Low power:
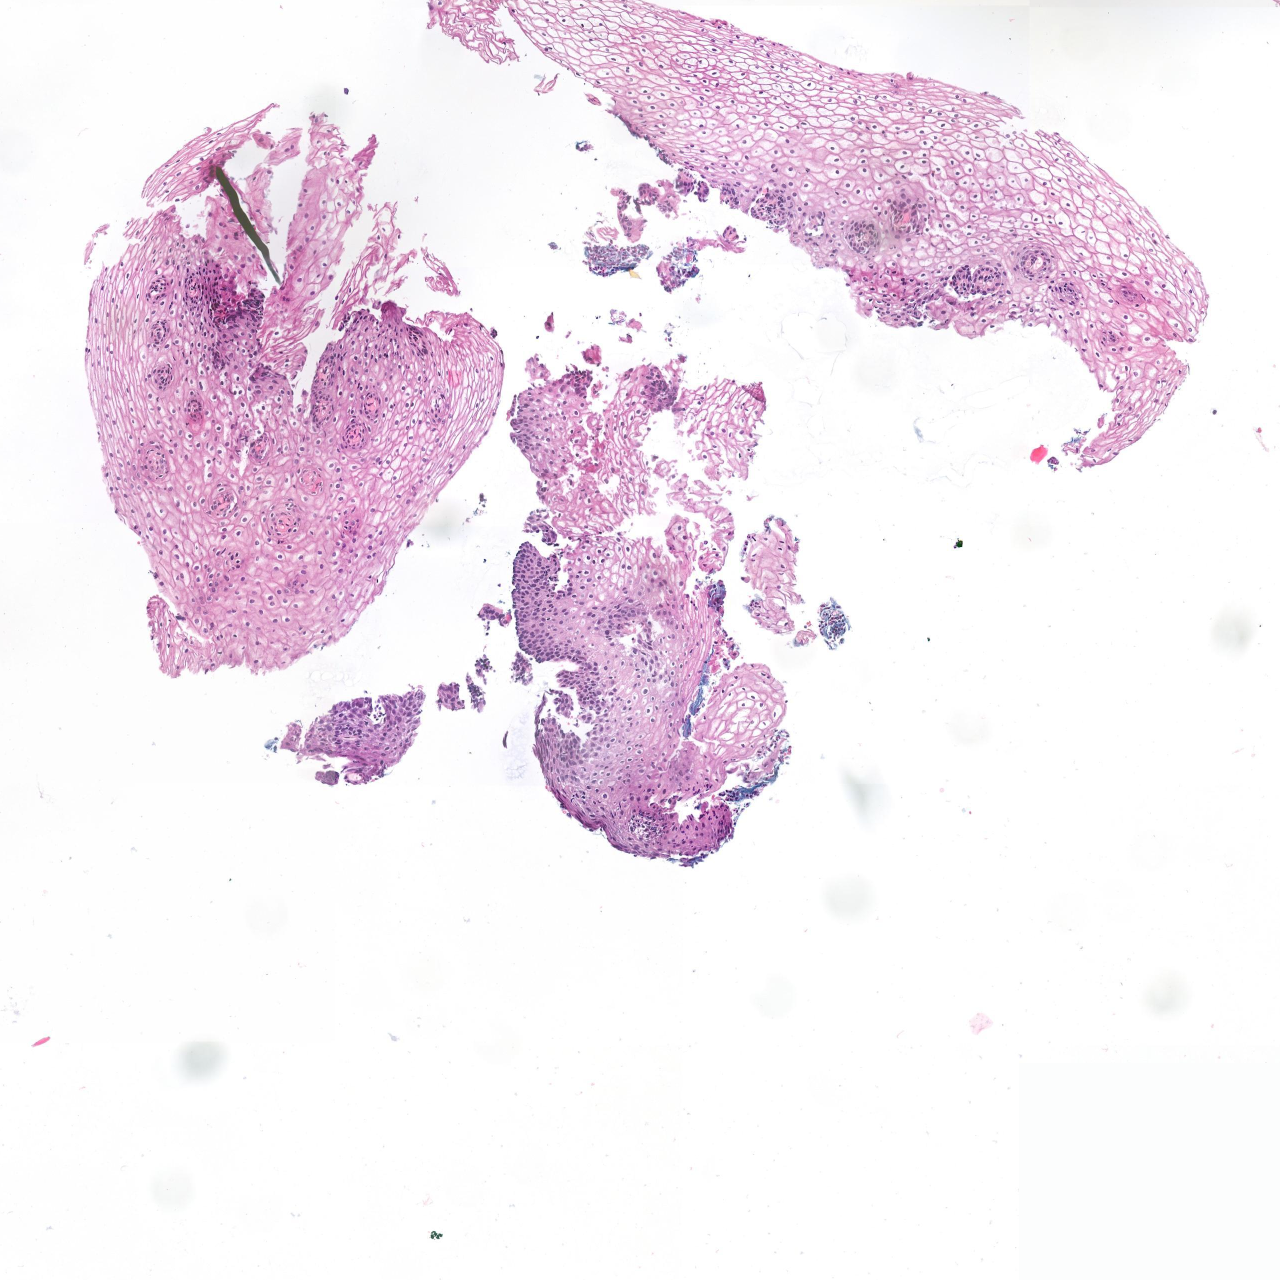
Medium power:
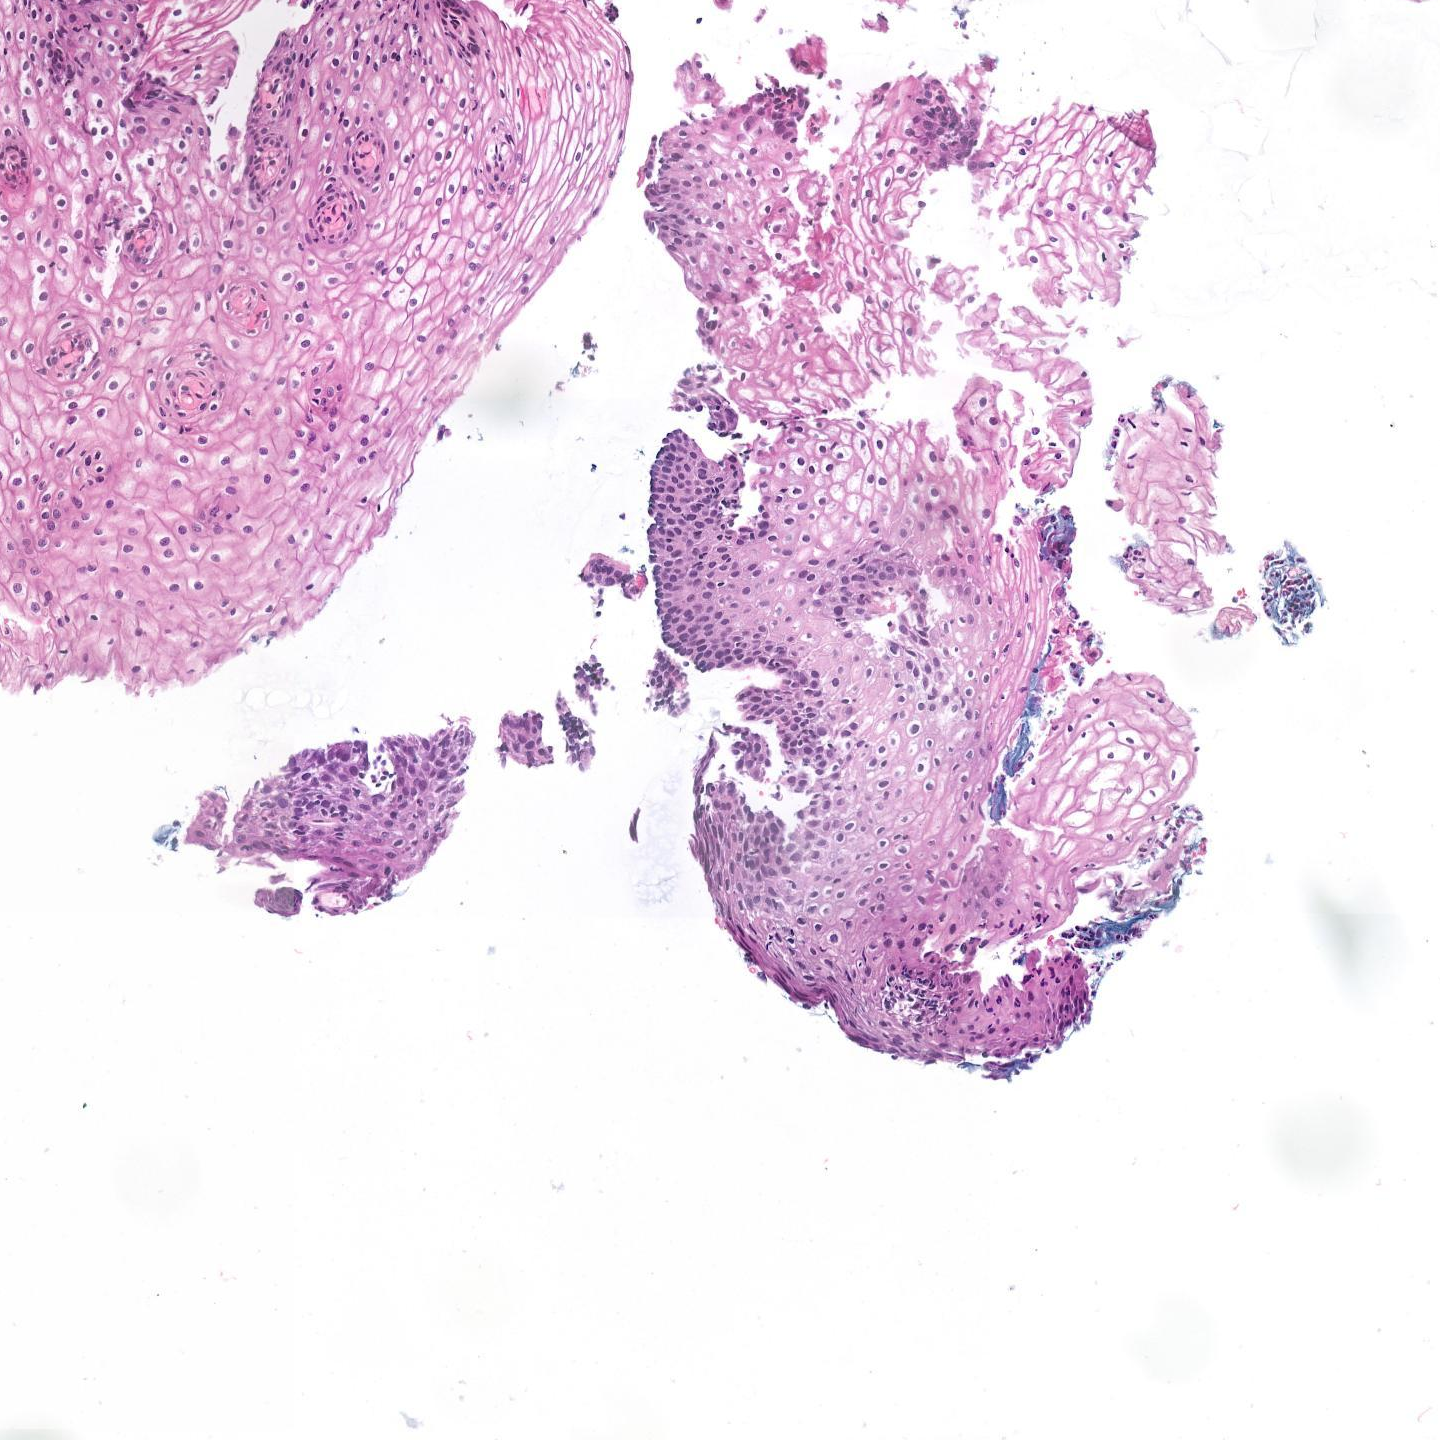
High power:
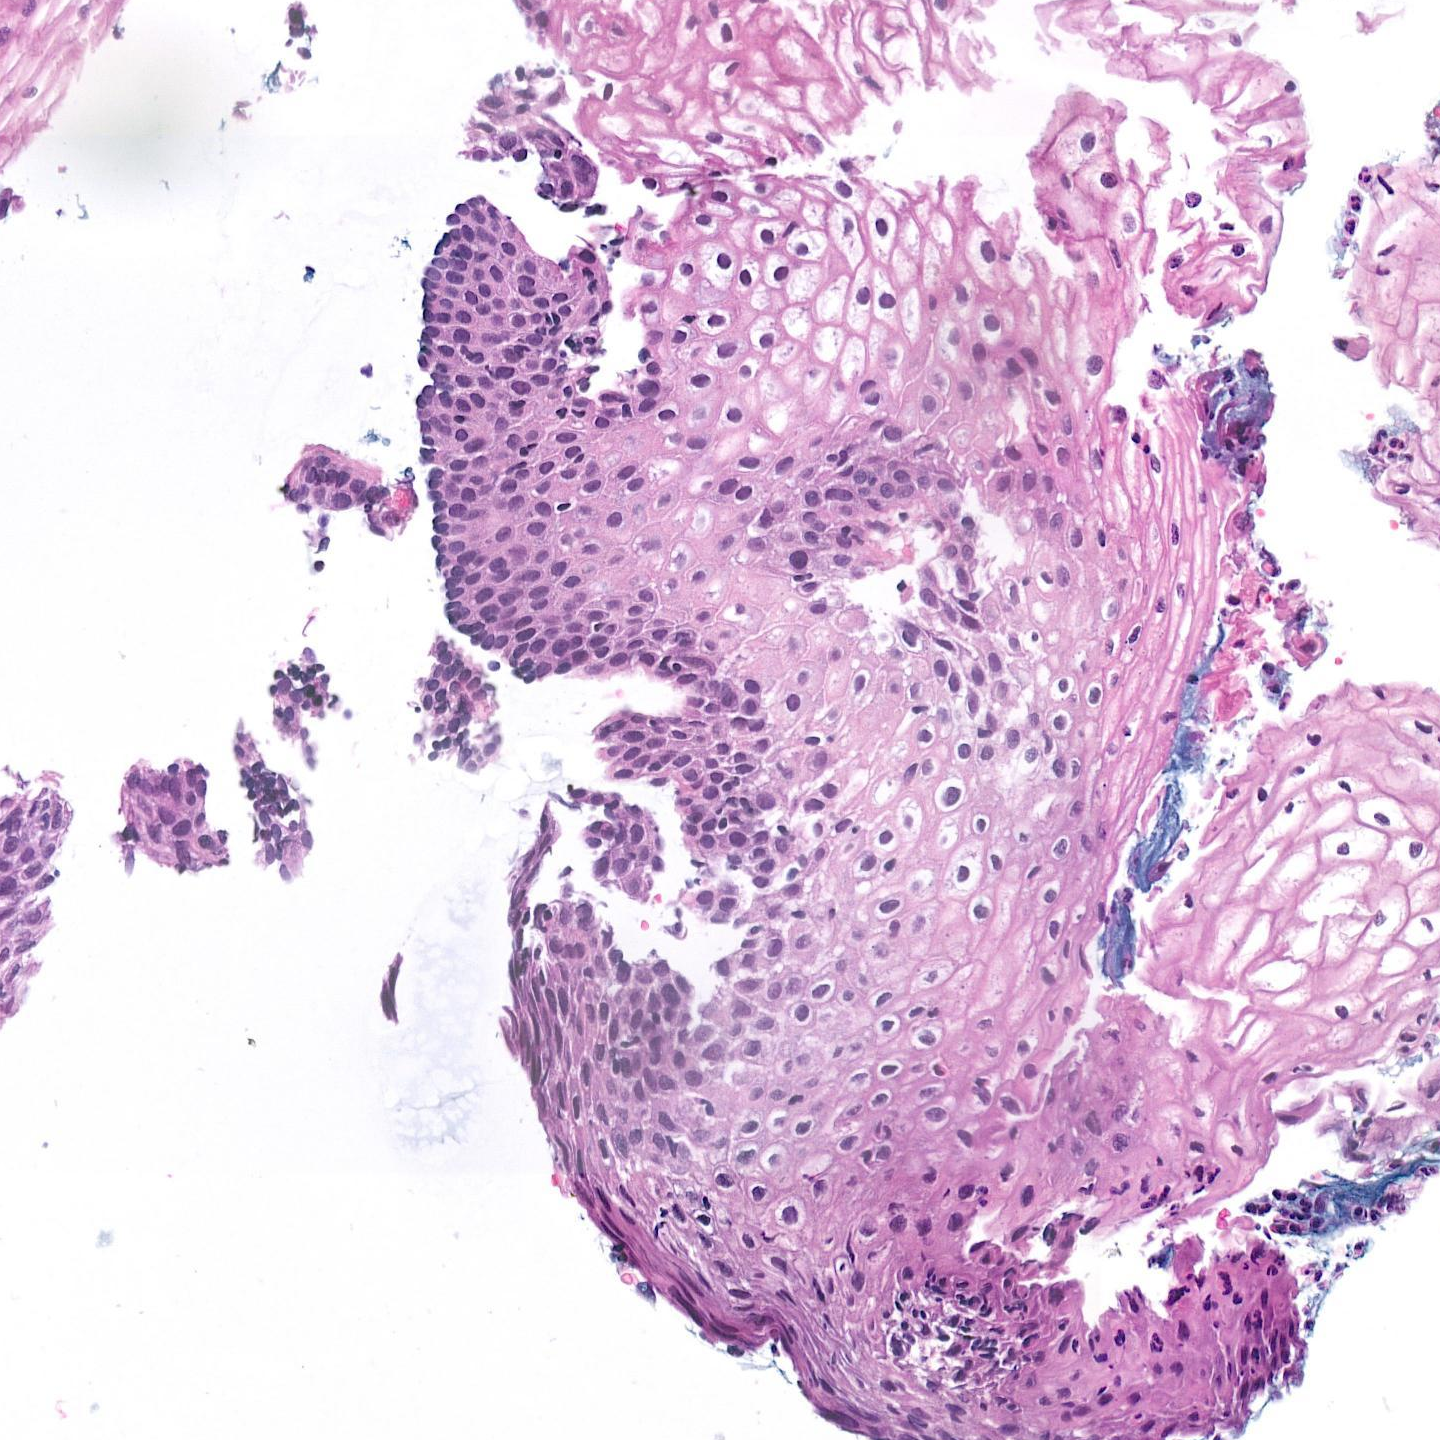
Cervical biopsy.
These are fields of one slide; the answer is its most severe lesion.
Benign (normal or subnormal).